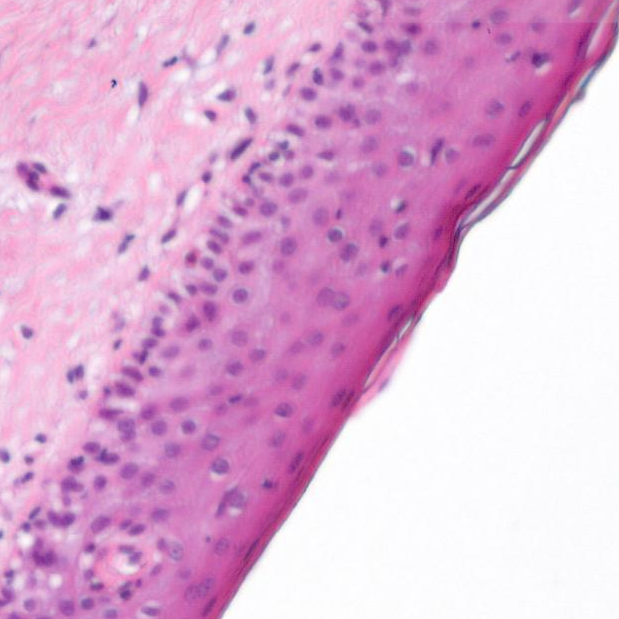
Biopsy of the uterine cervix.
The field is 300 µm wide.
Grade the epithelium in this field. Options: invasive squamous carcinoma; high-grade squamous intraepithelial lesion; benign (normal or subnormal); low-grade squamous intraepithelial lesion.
Benign (normal or subnormal).